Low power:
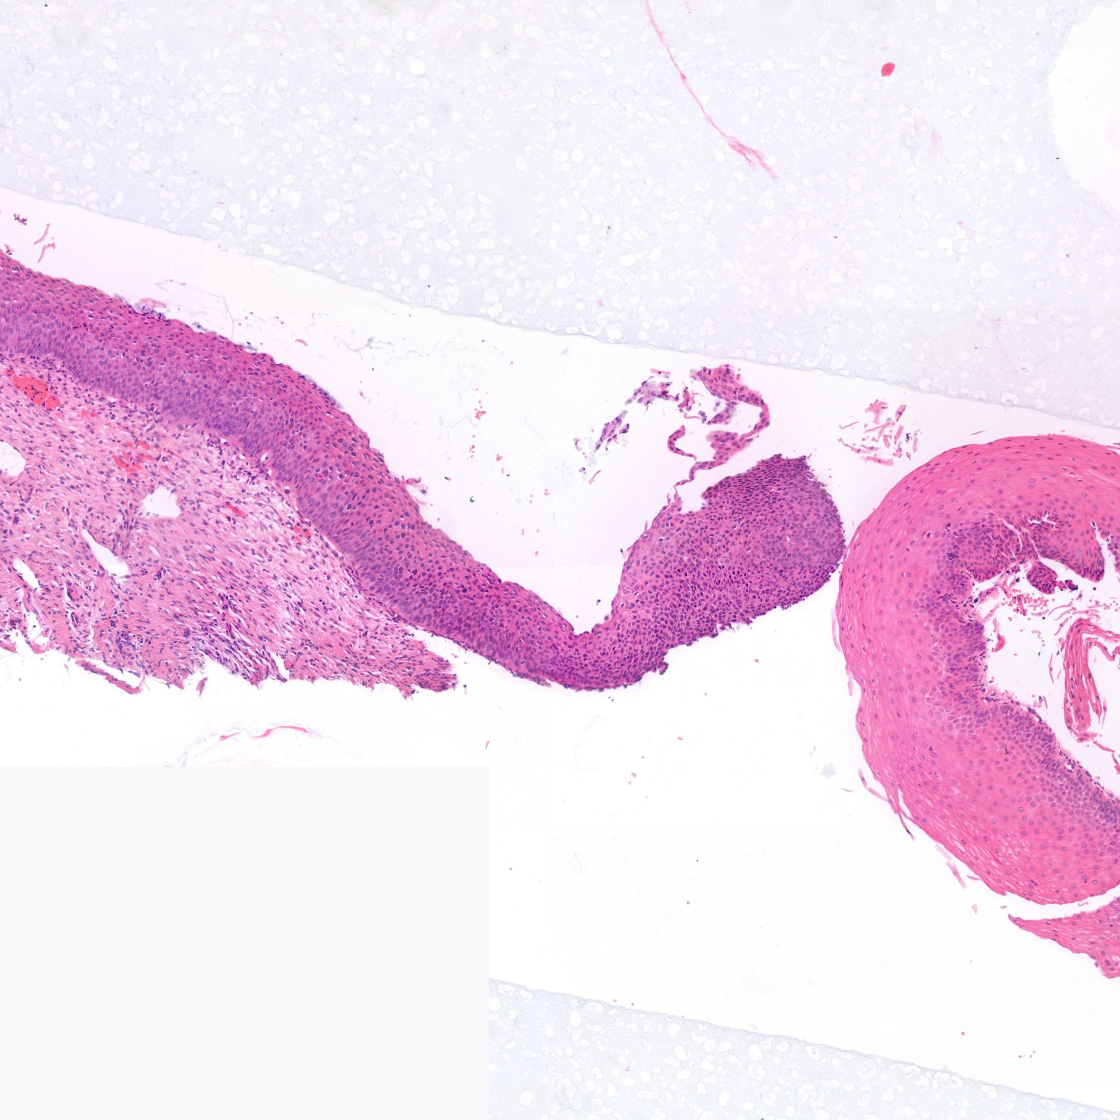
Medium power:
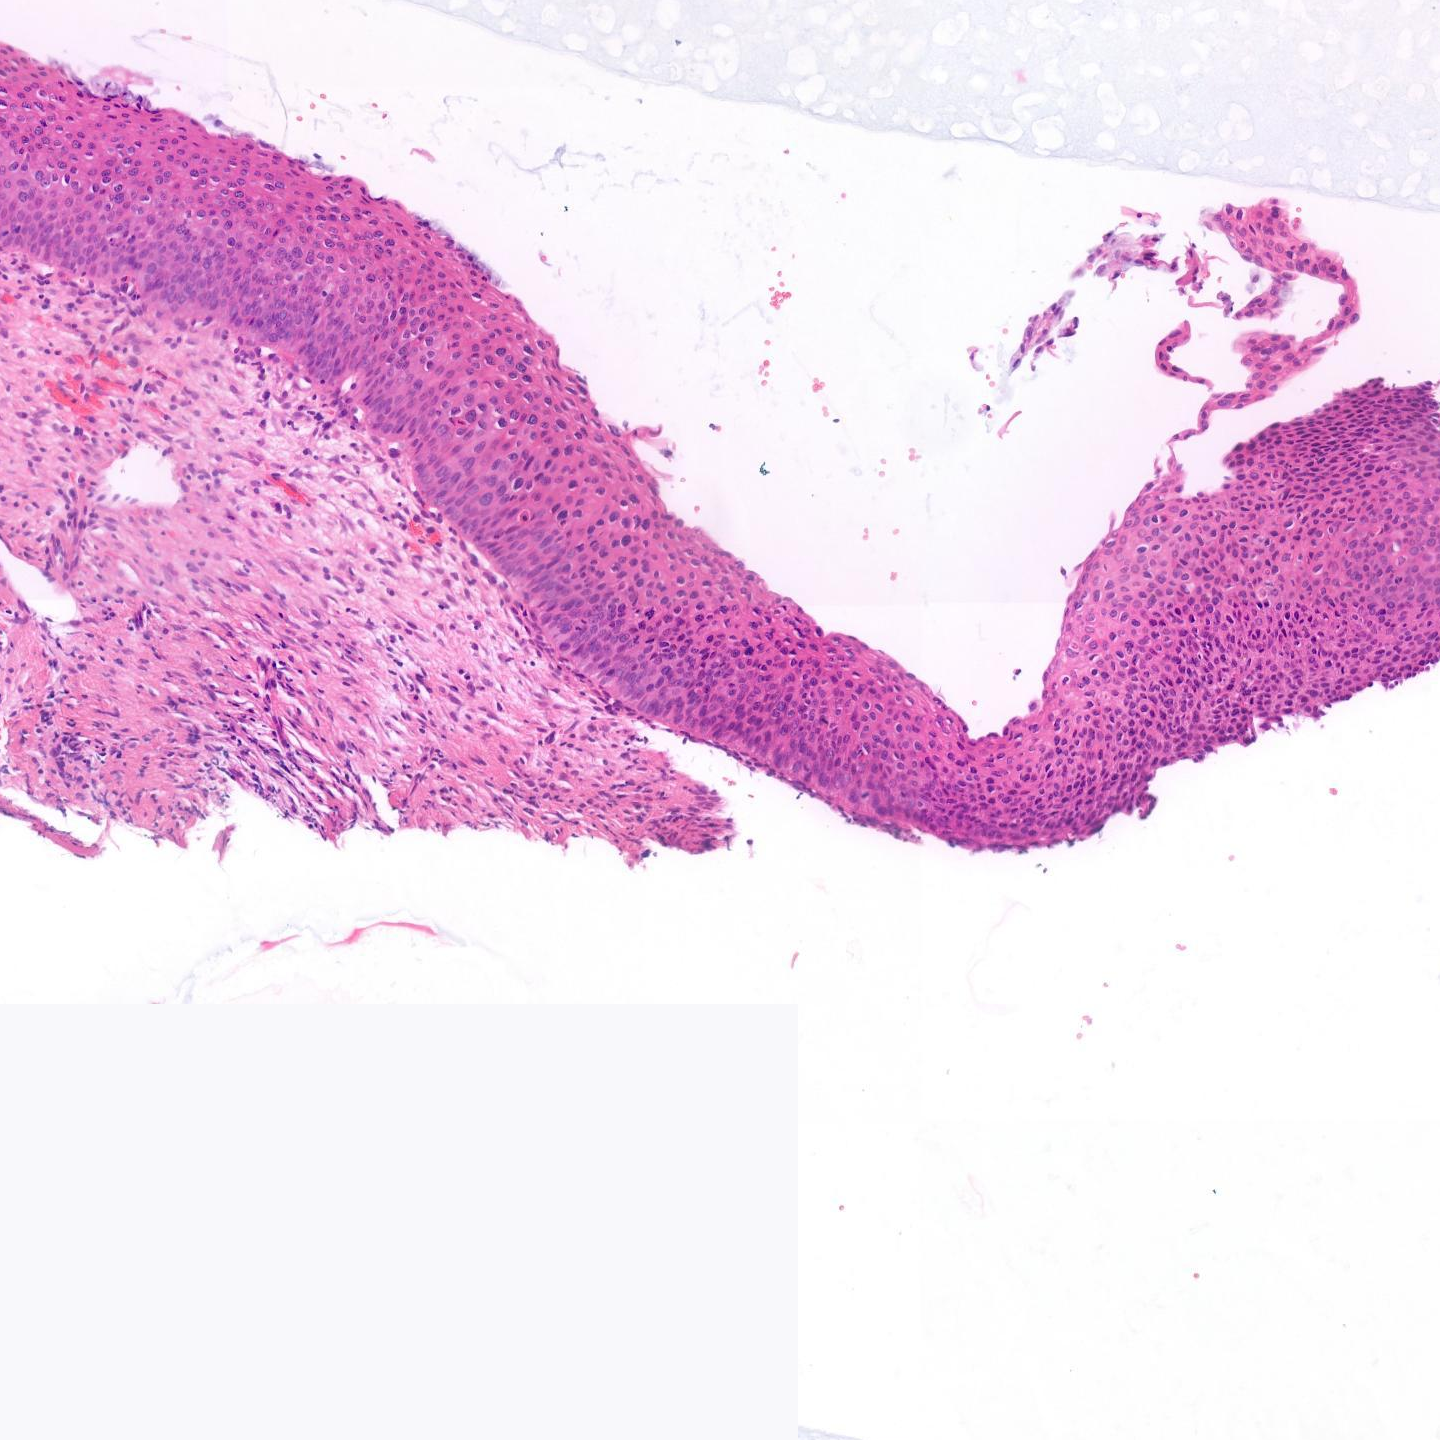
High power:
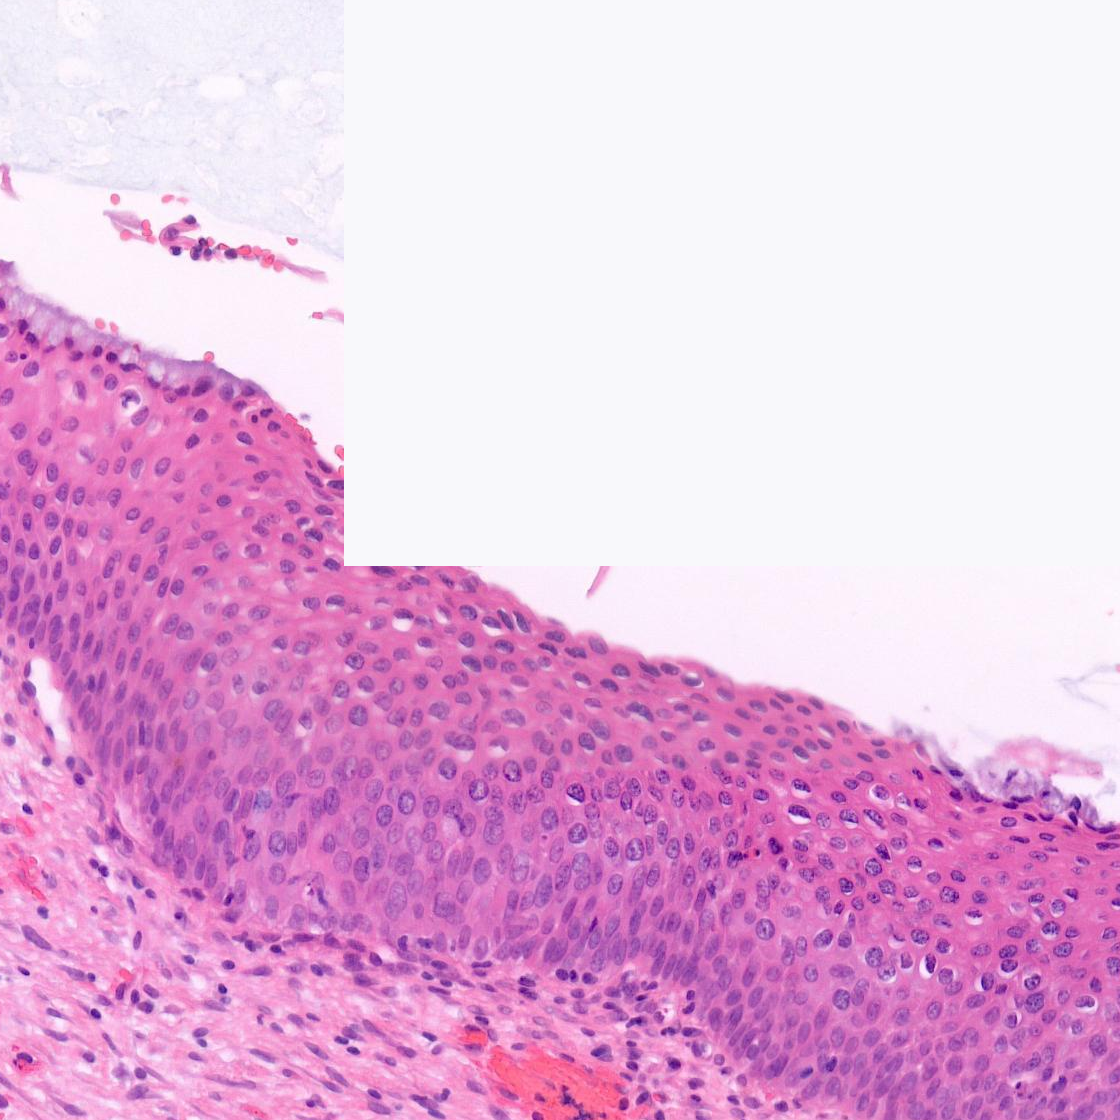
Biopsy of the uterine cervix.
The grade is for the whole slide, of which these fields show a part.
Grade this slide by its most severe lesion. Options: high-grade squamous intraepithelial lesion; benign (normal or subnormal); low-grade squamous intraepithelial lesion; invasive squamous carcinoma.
High-grade squamous intraepithelial lesion.